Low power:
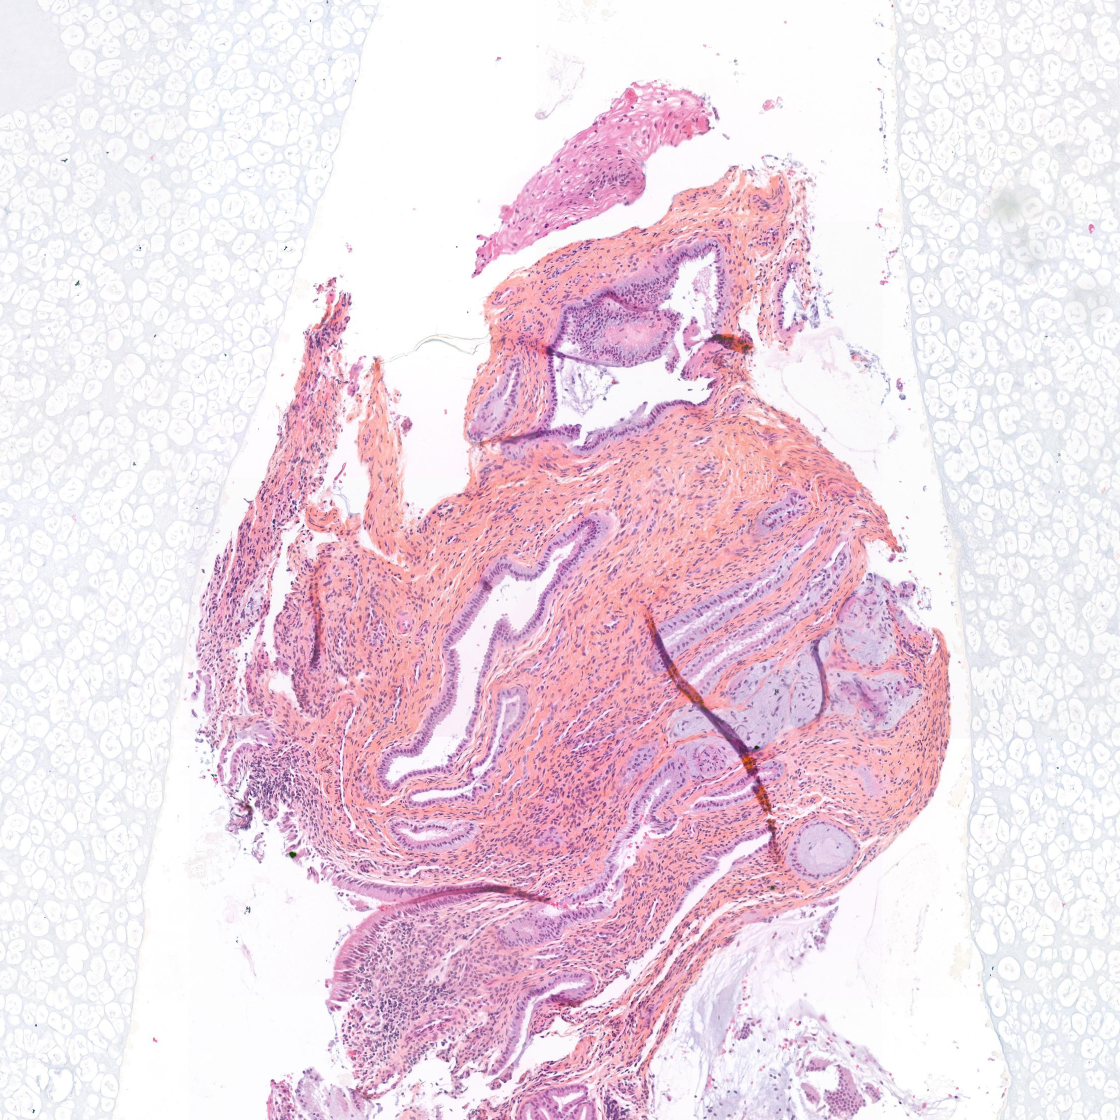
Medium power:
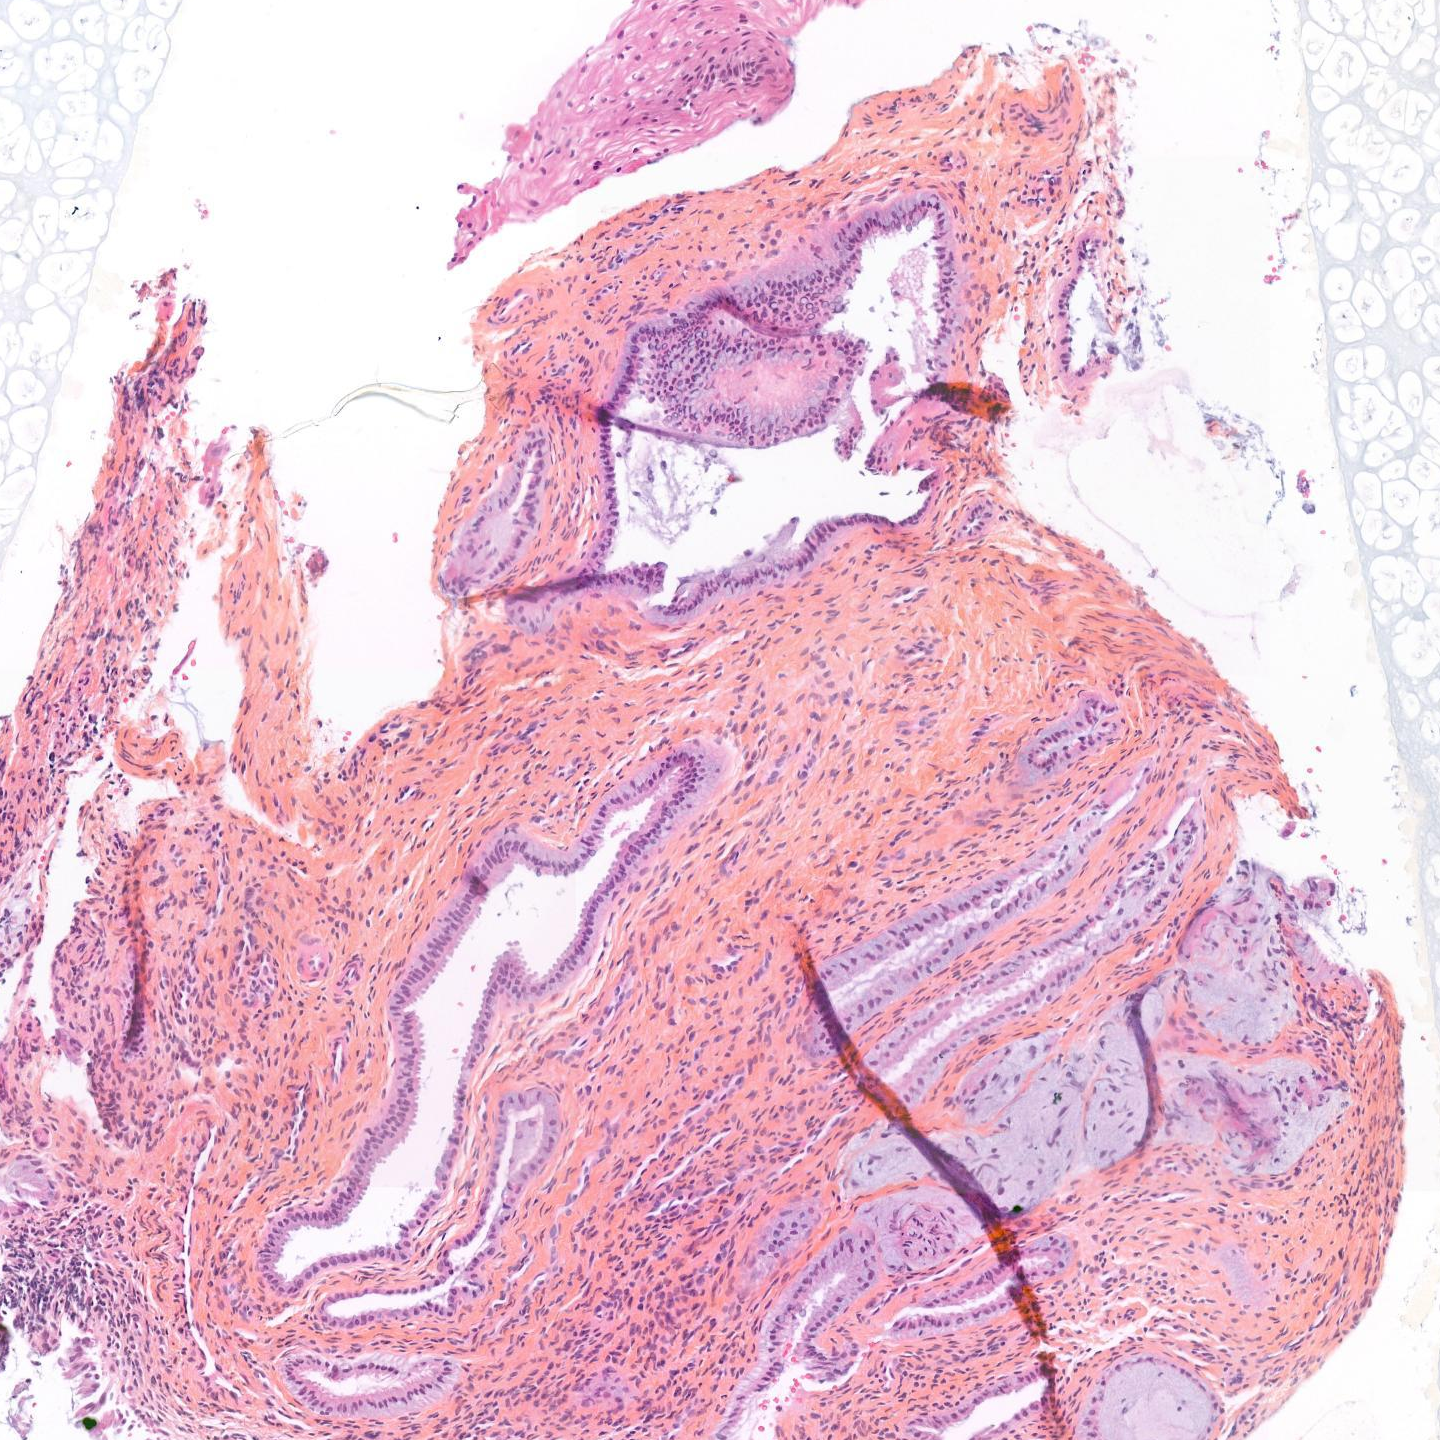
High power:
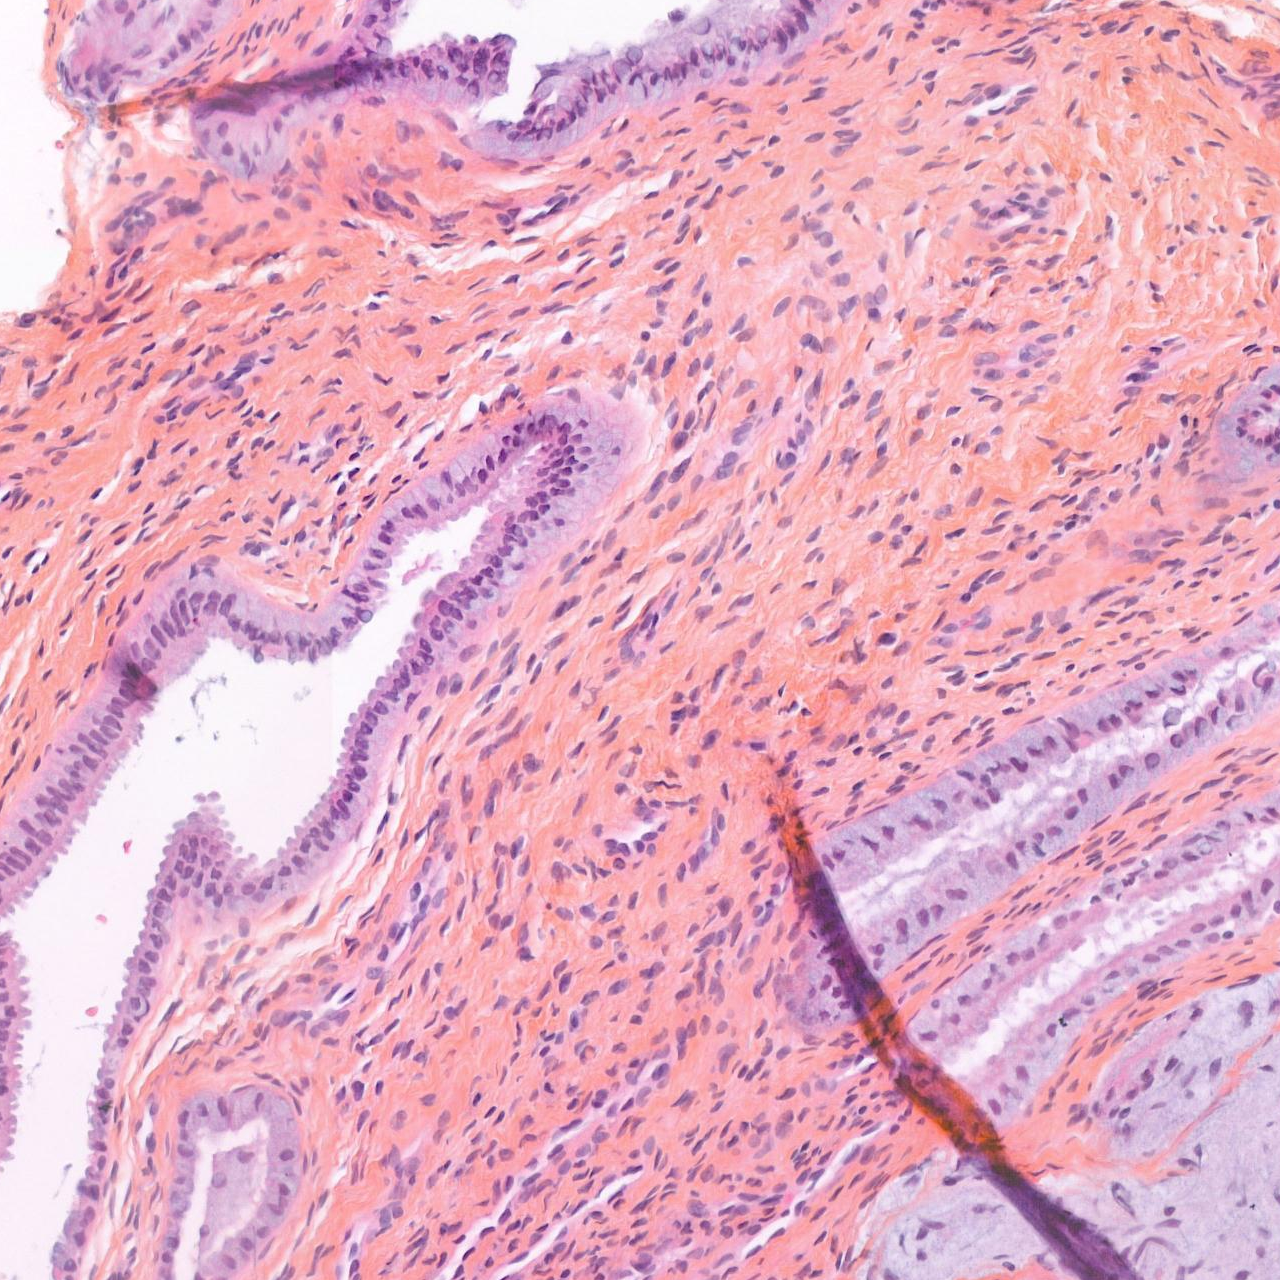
Biopsy of the uterine cervix.
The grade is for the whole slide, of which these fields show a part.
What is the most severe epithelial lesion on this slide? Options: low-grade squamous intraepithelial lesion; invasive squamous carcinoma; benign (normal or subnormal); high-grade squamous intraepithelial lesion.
Benign (normal or subnormal).